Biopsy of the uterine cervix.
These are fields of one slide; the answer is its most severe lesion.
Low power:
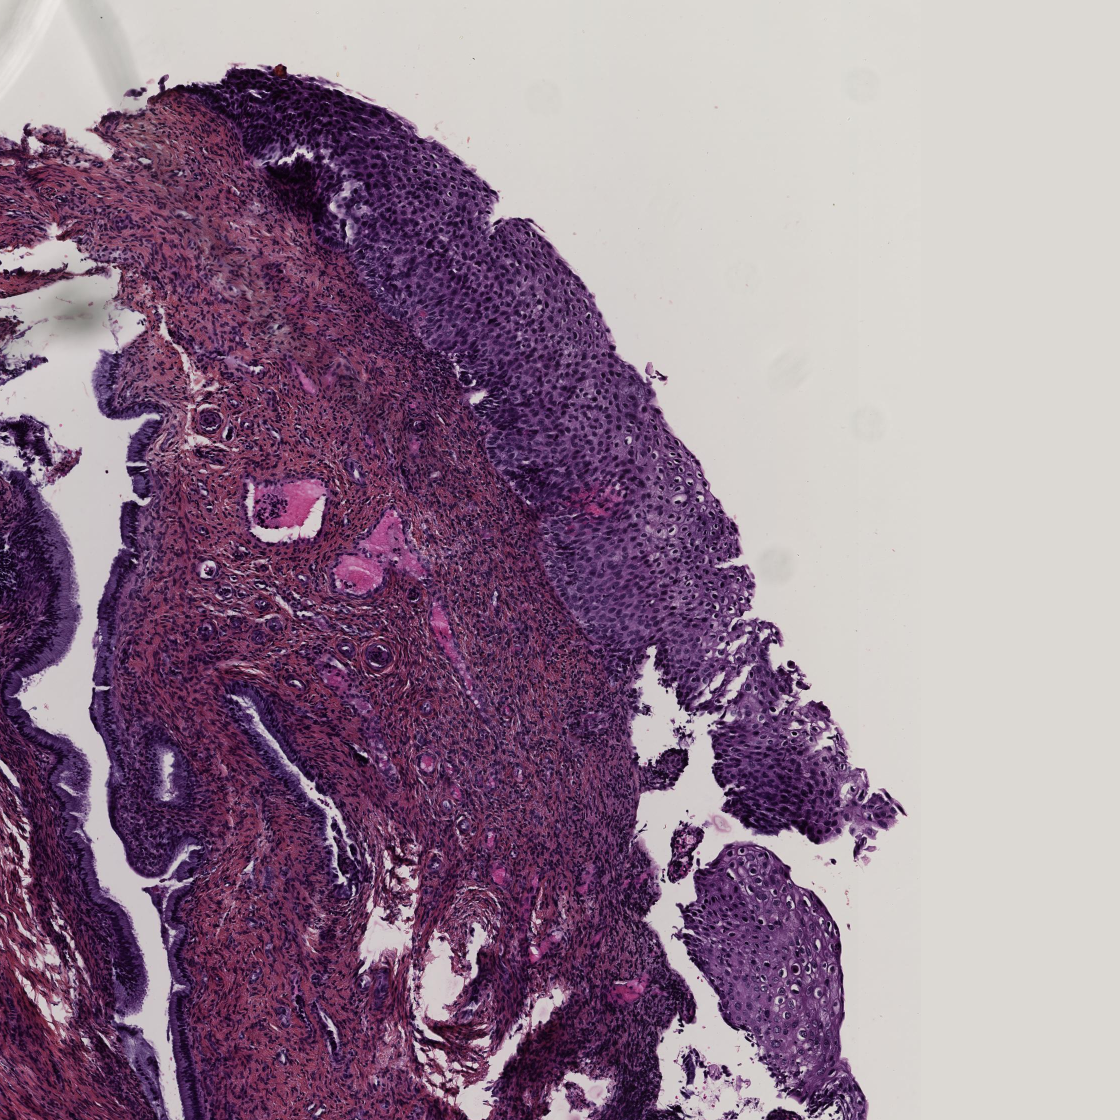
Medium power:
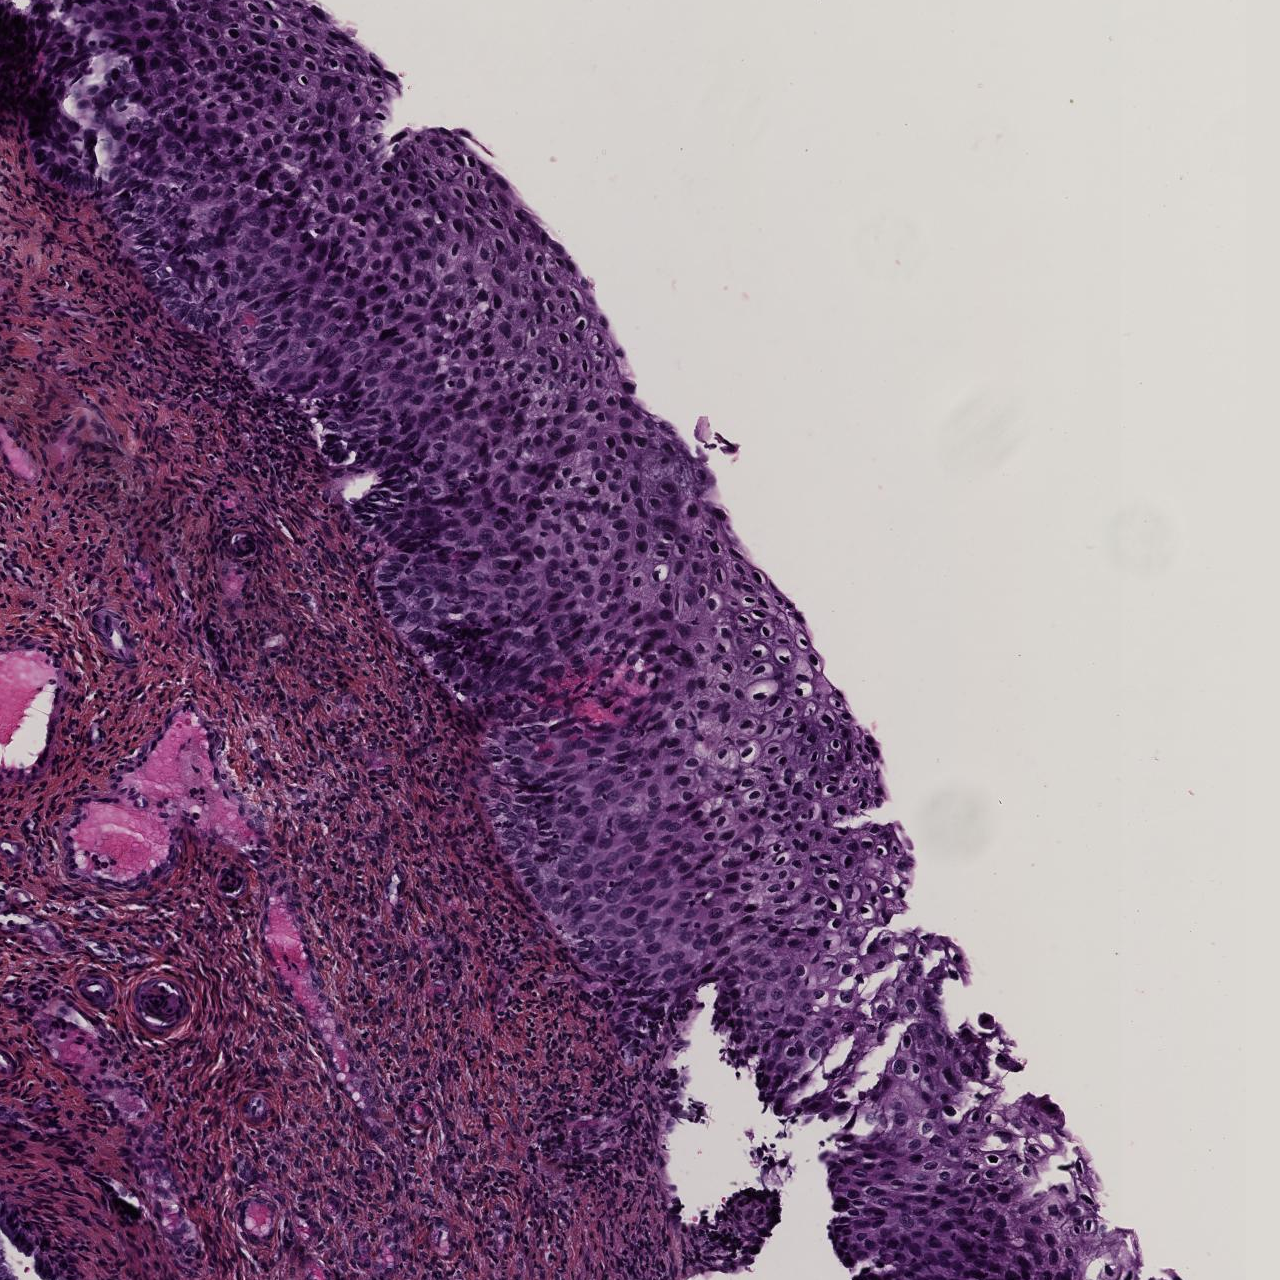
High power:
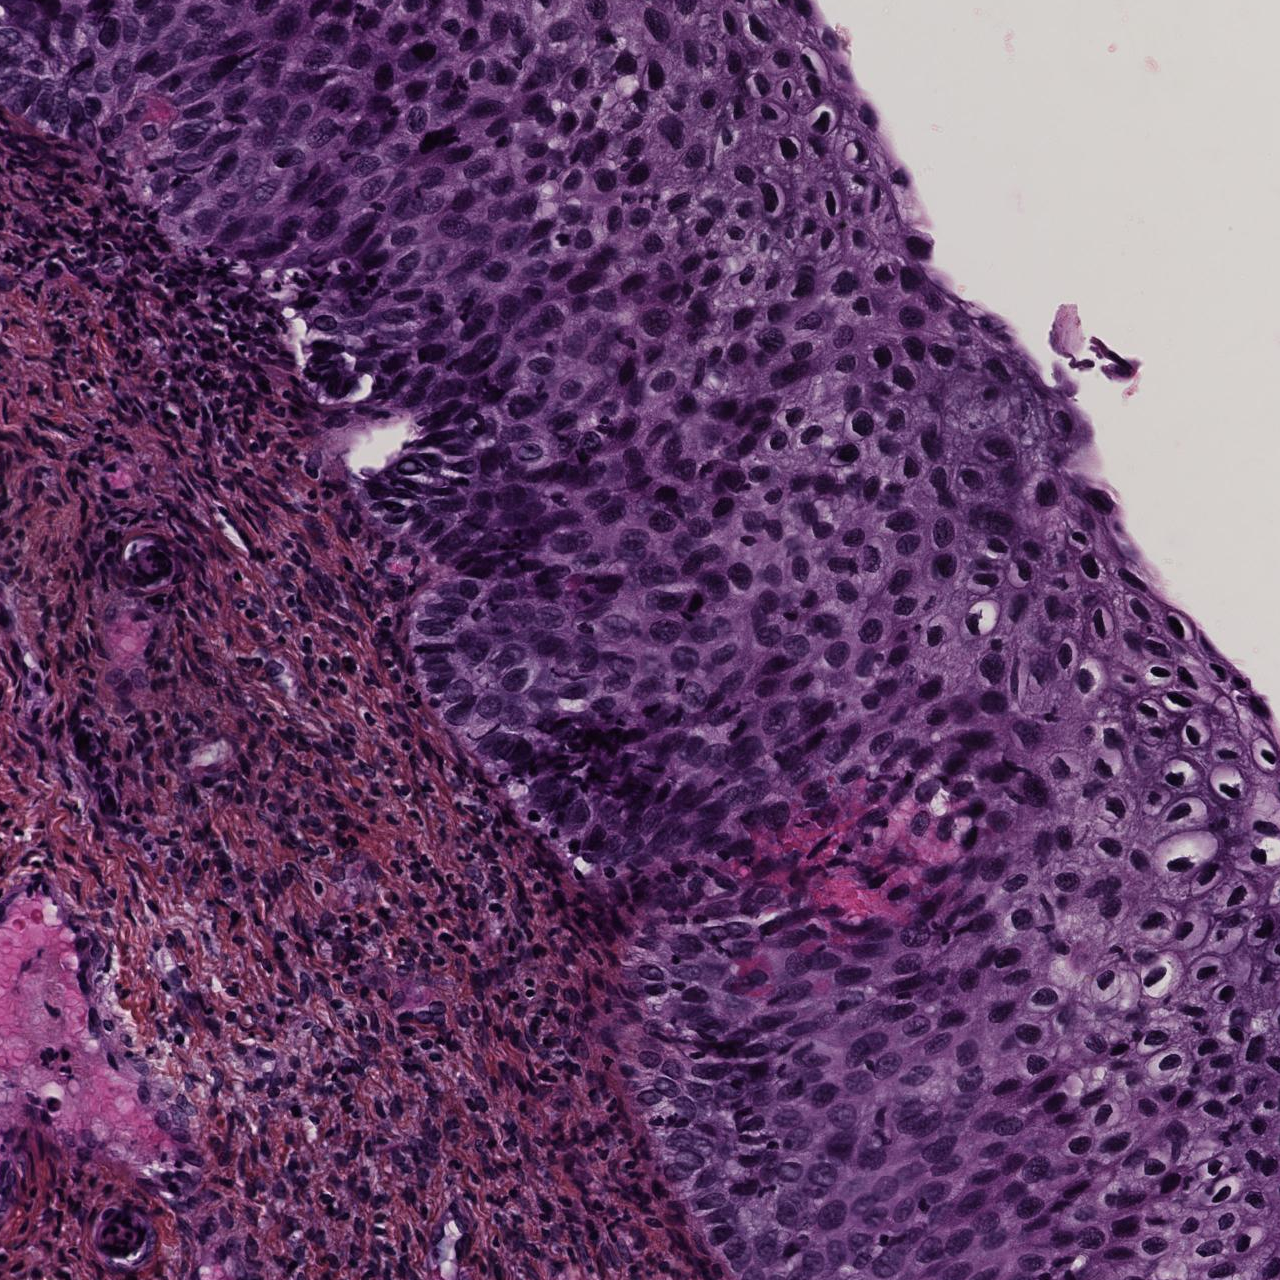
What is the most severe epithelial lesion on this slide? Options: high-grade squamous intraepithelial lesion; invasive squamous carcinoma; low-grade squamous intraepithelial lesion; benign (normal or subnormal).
High-grade squamous intraepithelial lesion.